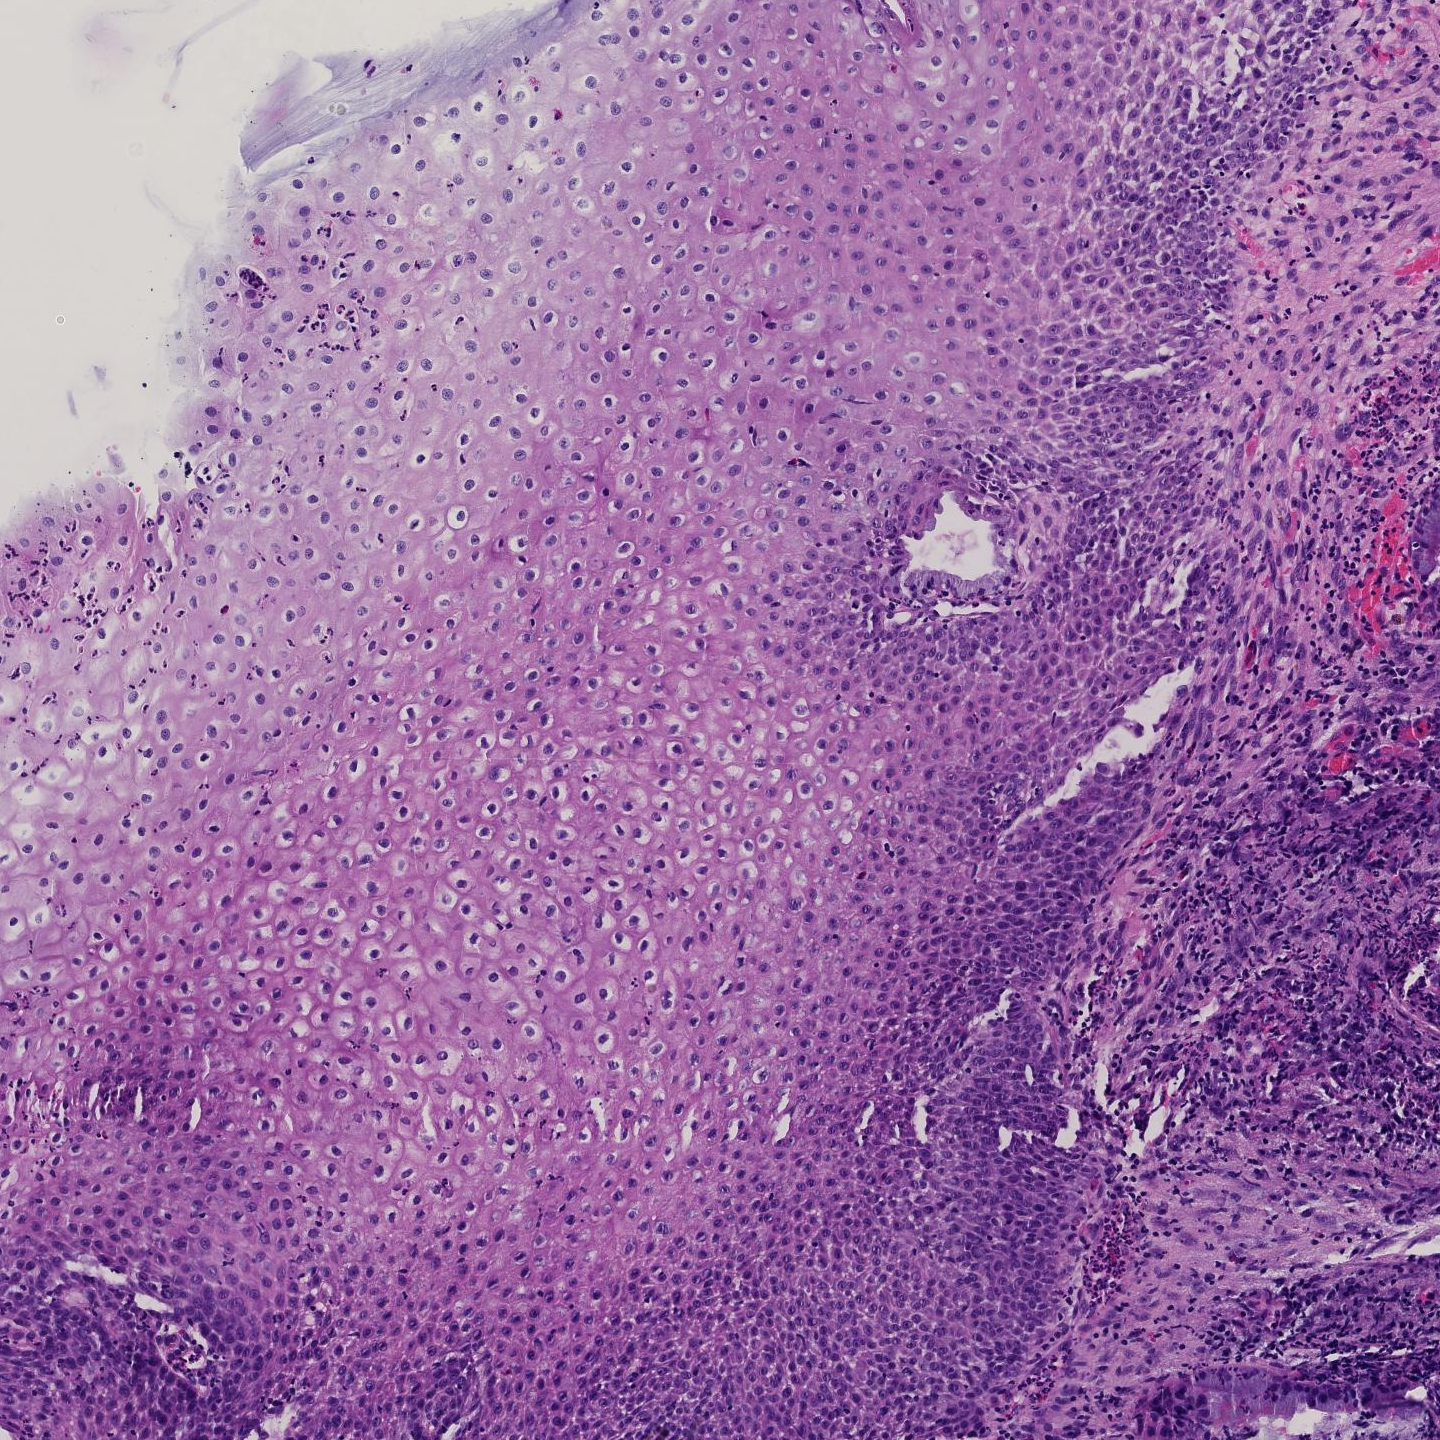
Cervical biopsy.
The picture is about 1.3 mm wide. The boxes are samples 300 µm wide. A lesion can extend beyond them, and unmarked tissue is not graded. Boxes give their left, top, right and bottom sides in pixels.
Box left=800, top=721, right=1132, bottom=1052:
Benign (normal or subnormal).
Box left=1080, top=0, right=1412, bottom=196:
Benign (normal or subnormal).